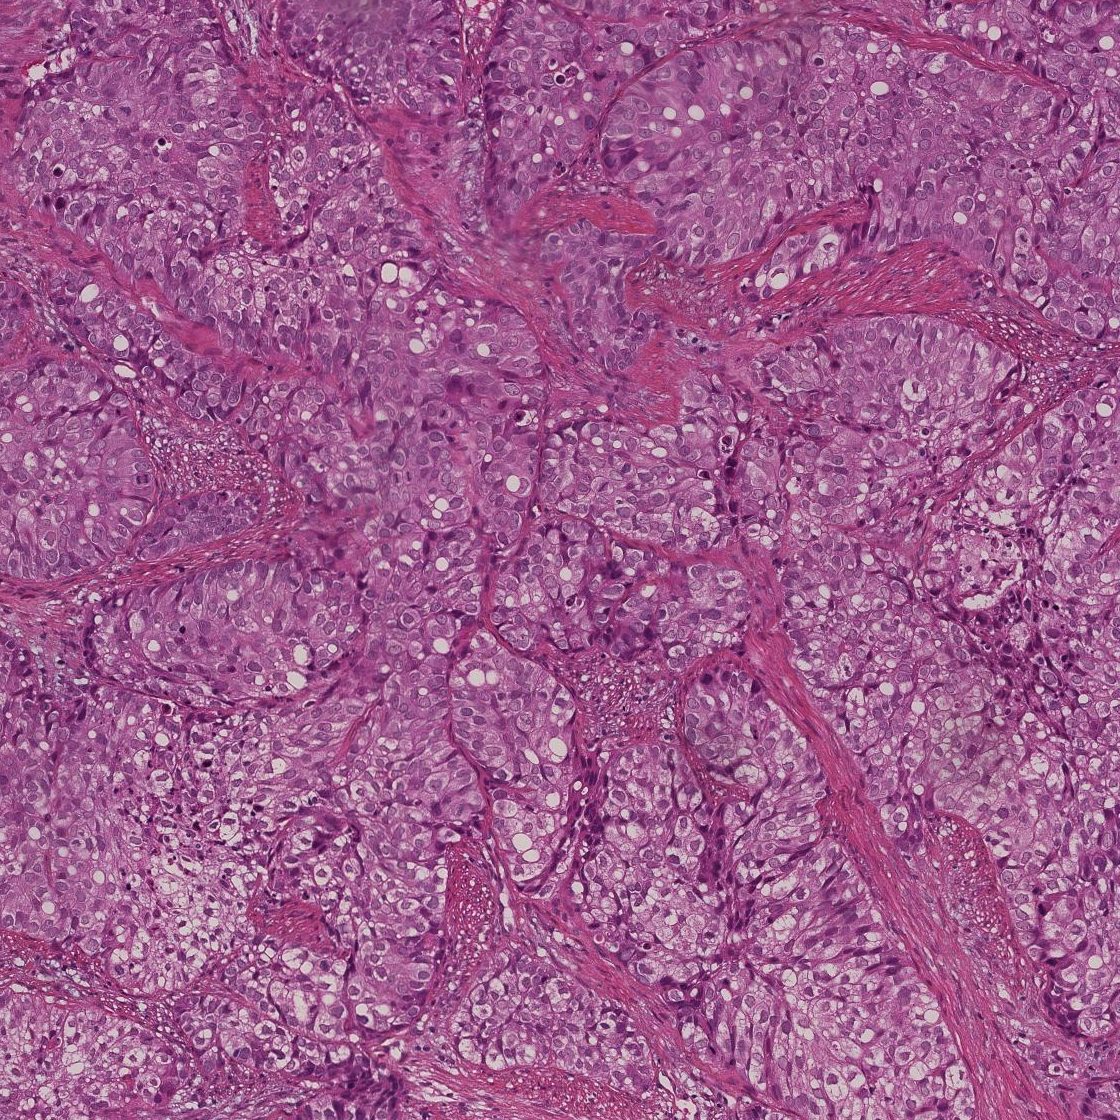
Cervical biopsy.
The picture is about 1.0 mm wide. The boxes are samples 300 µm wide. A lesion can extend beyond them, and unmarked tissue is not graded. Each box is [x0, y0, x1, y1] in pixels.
Invasive squamous carcinoma: [406, 167, 737, 498]; [590, 536, 921, 867]